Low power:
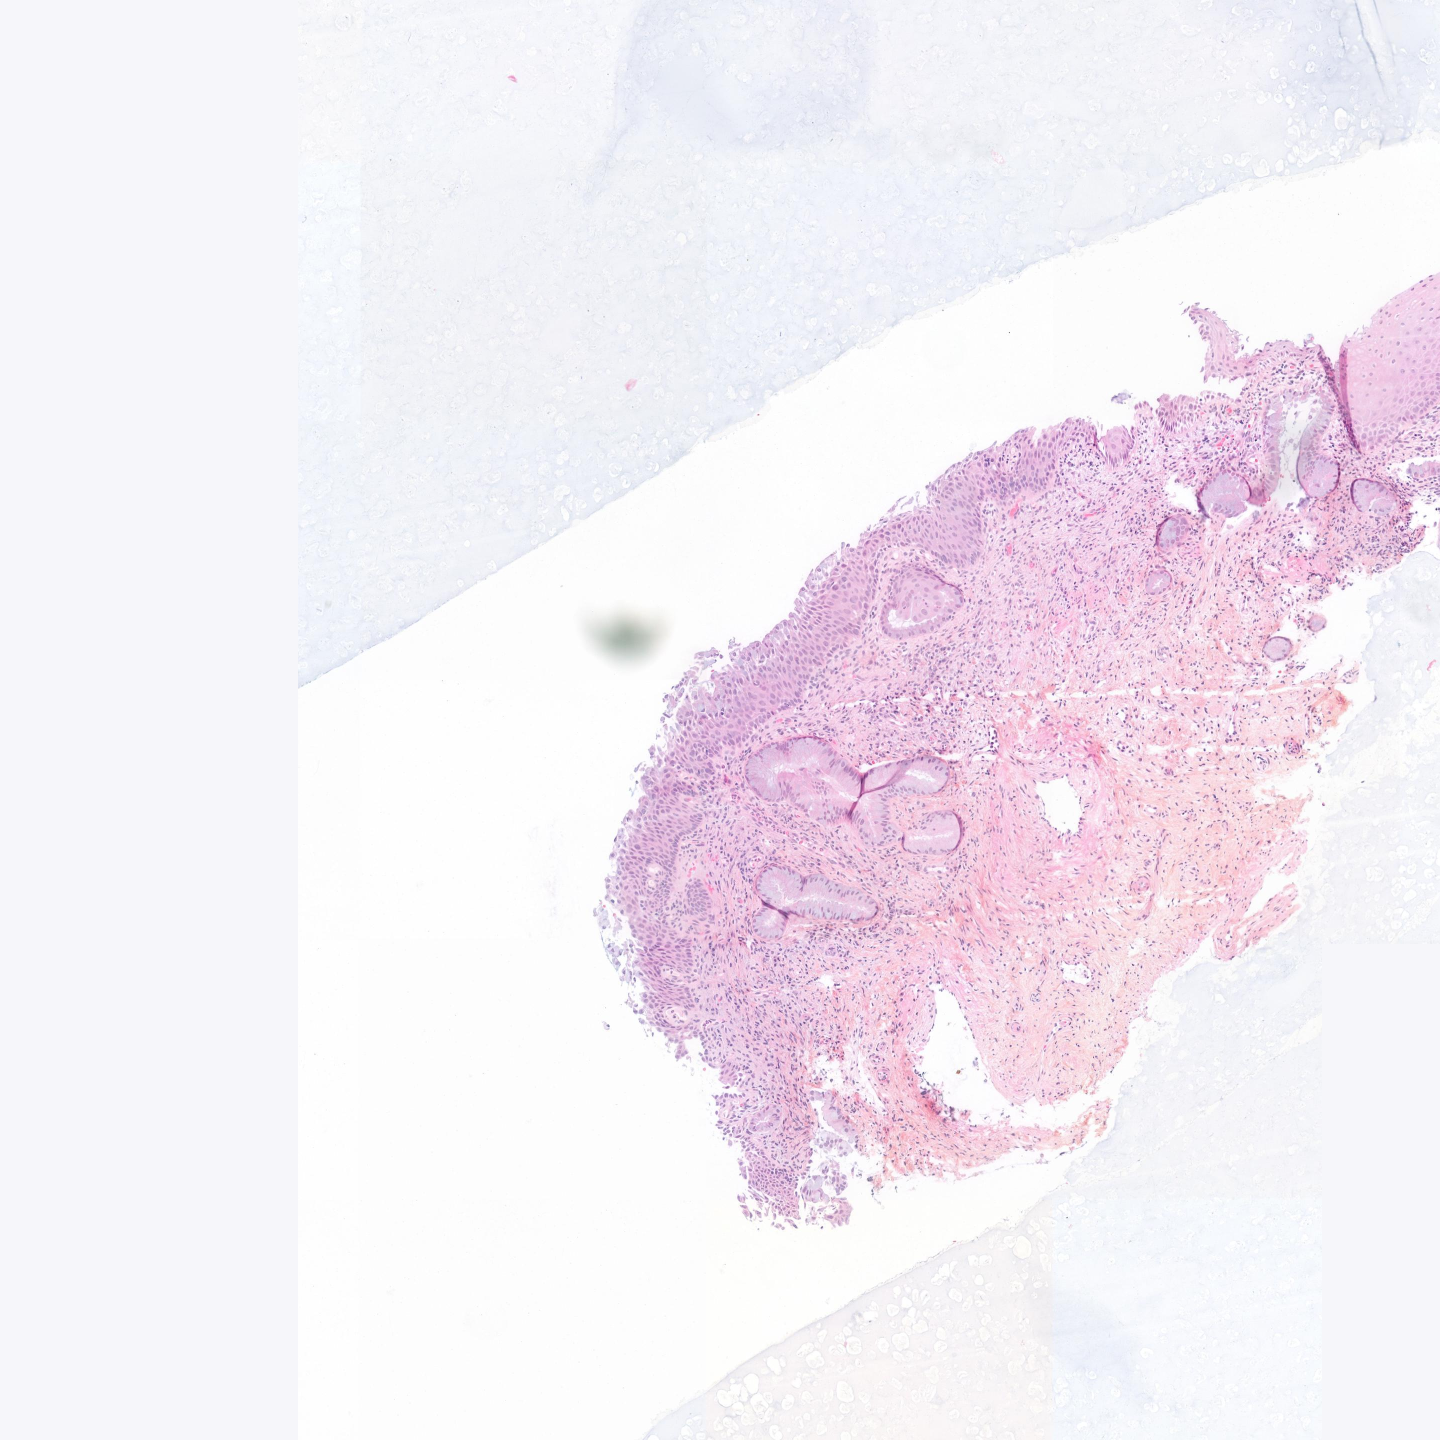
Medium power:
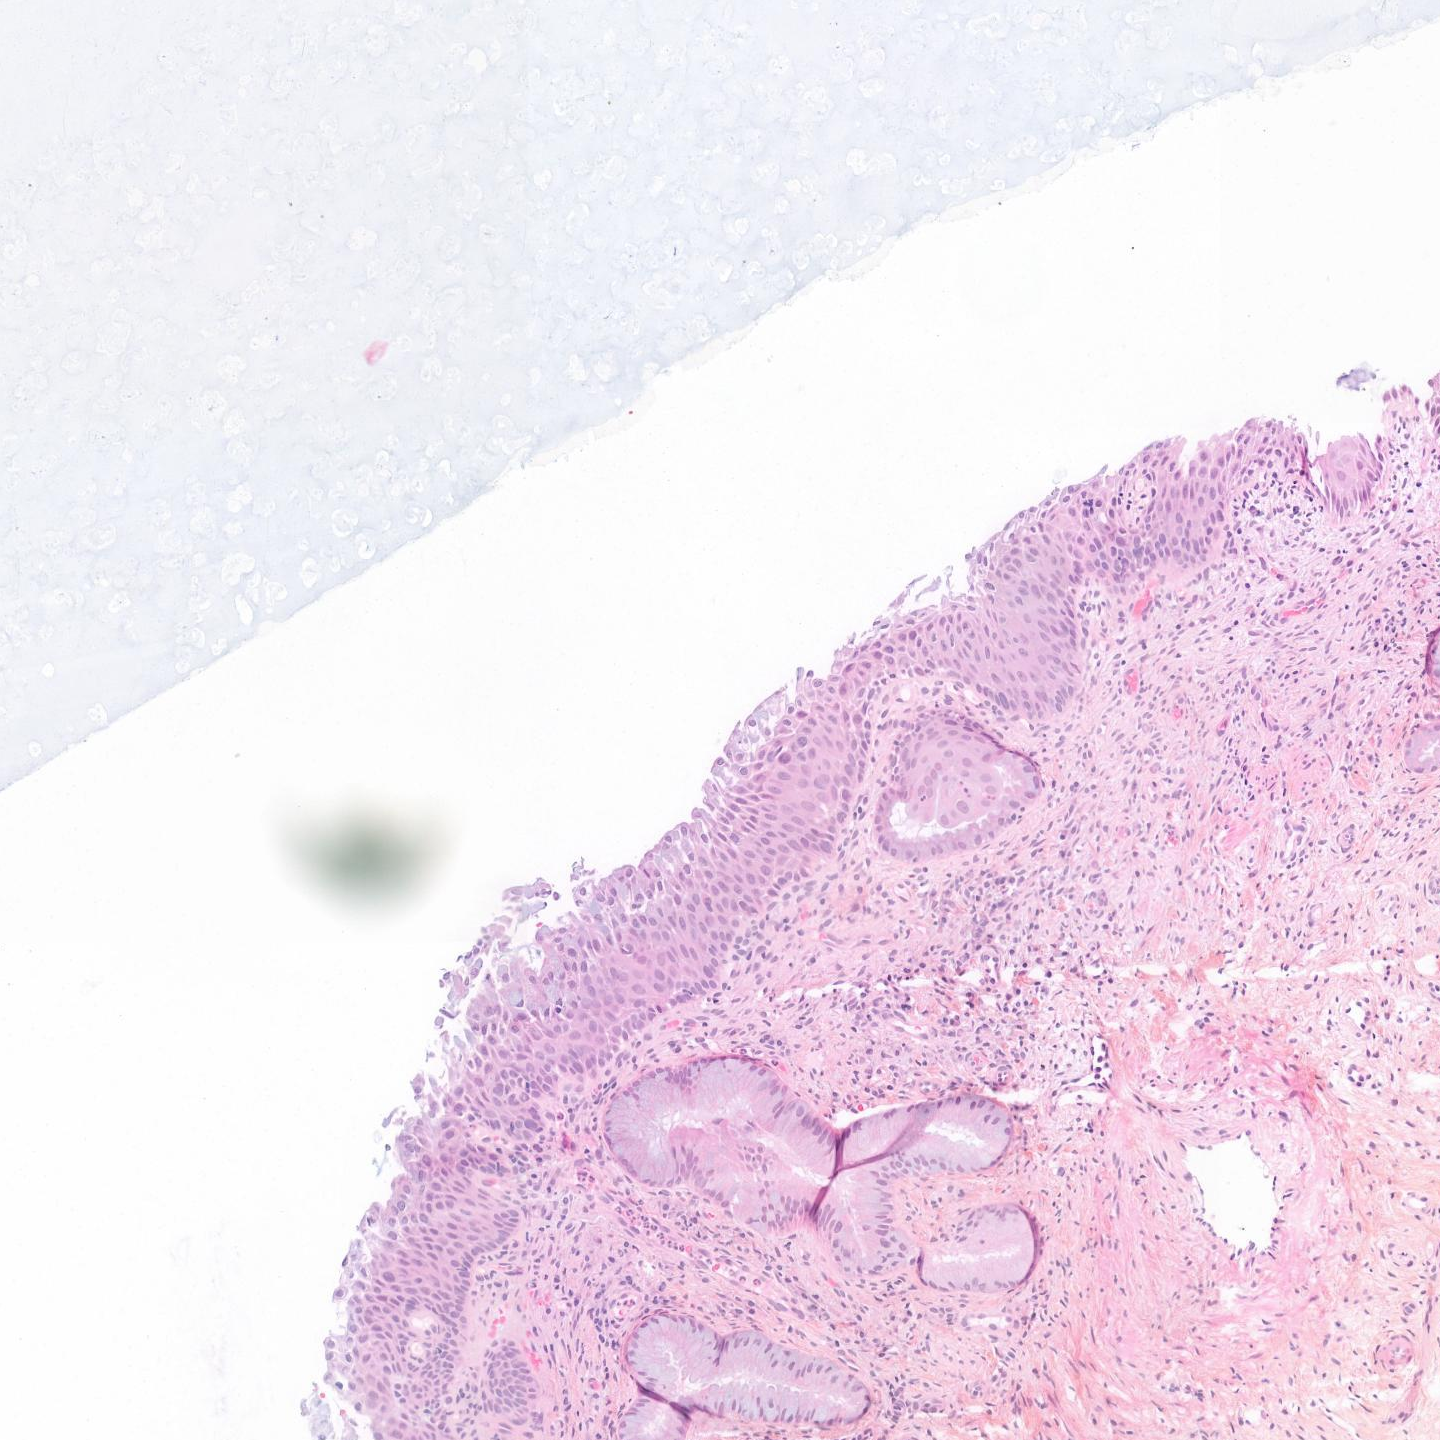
Biopsy of the uterine cervix.
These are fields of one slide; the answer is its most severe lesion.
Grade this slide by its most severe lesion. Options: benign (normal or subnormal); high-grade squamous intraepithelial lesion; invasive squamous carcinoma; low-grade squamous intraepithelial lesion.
Low-grade squamous intraepithelial lesion.